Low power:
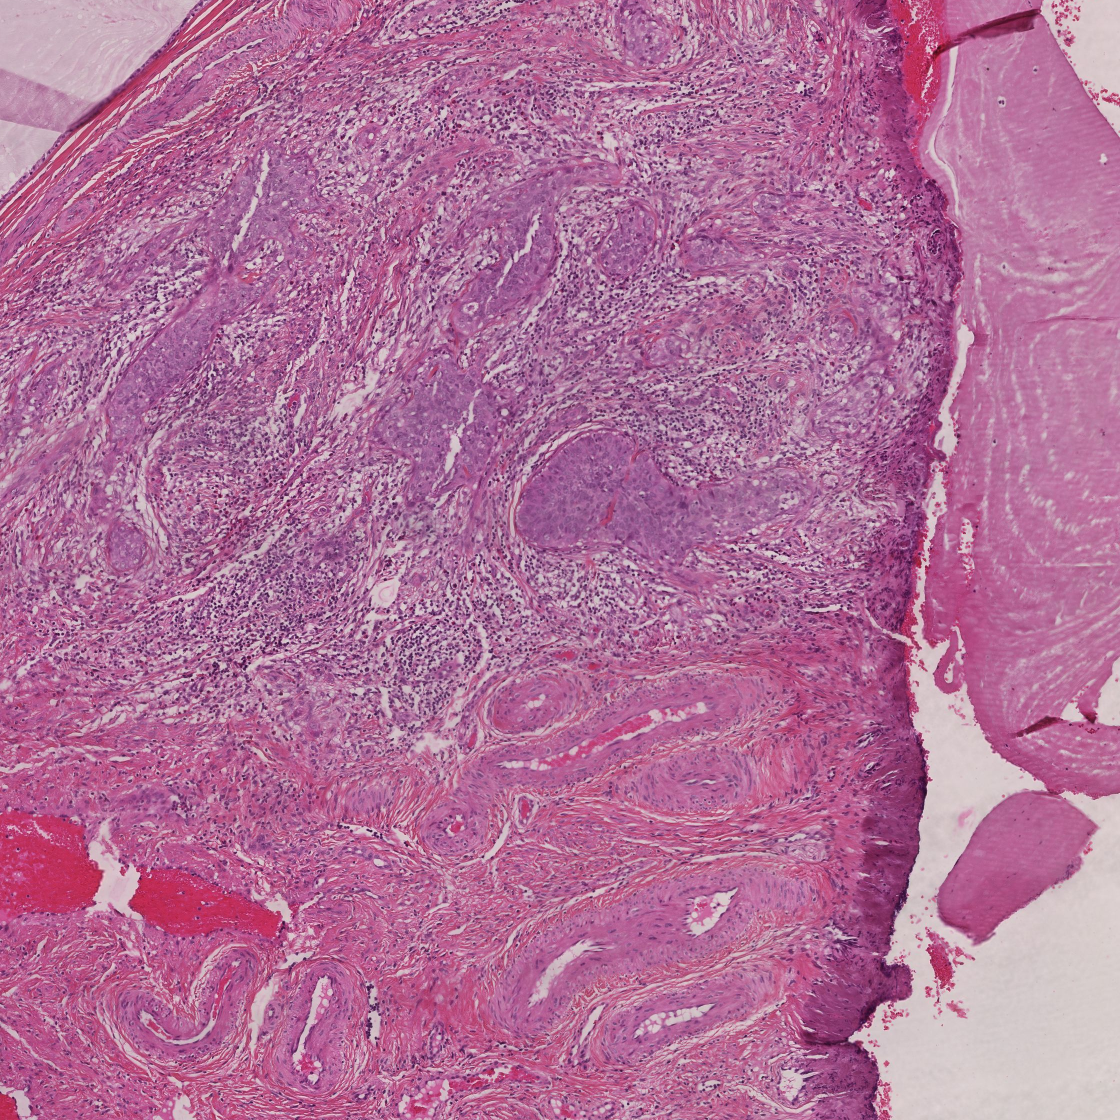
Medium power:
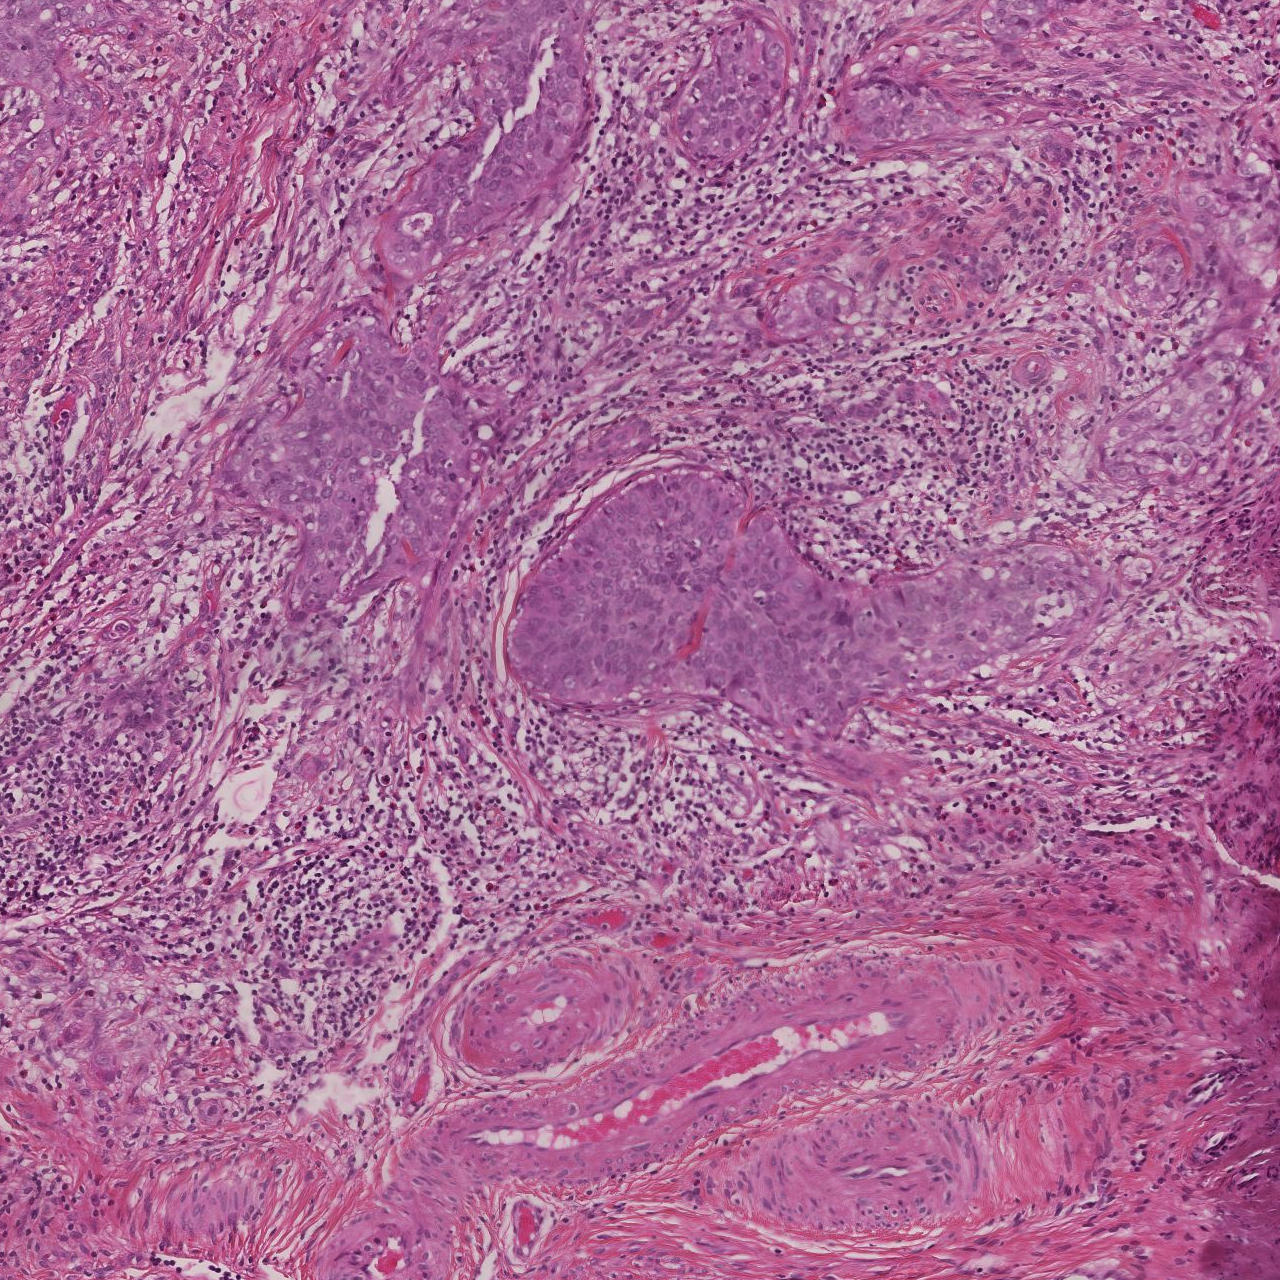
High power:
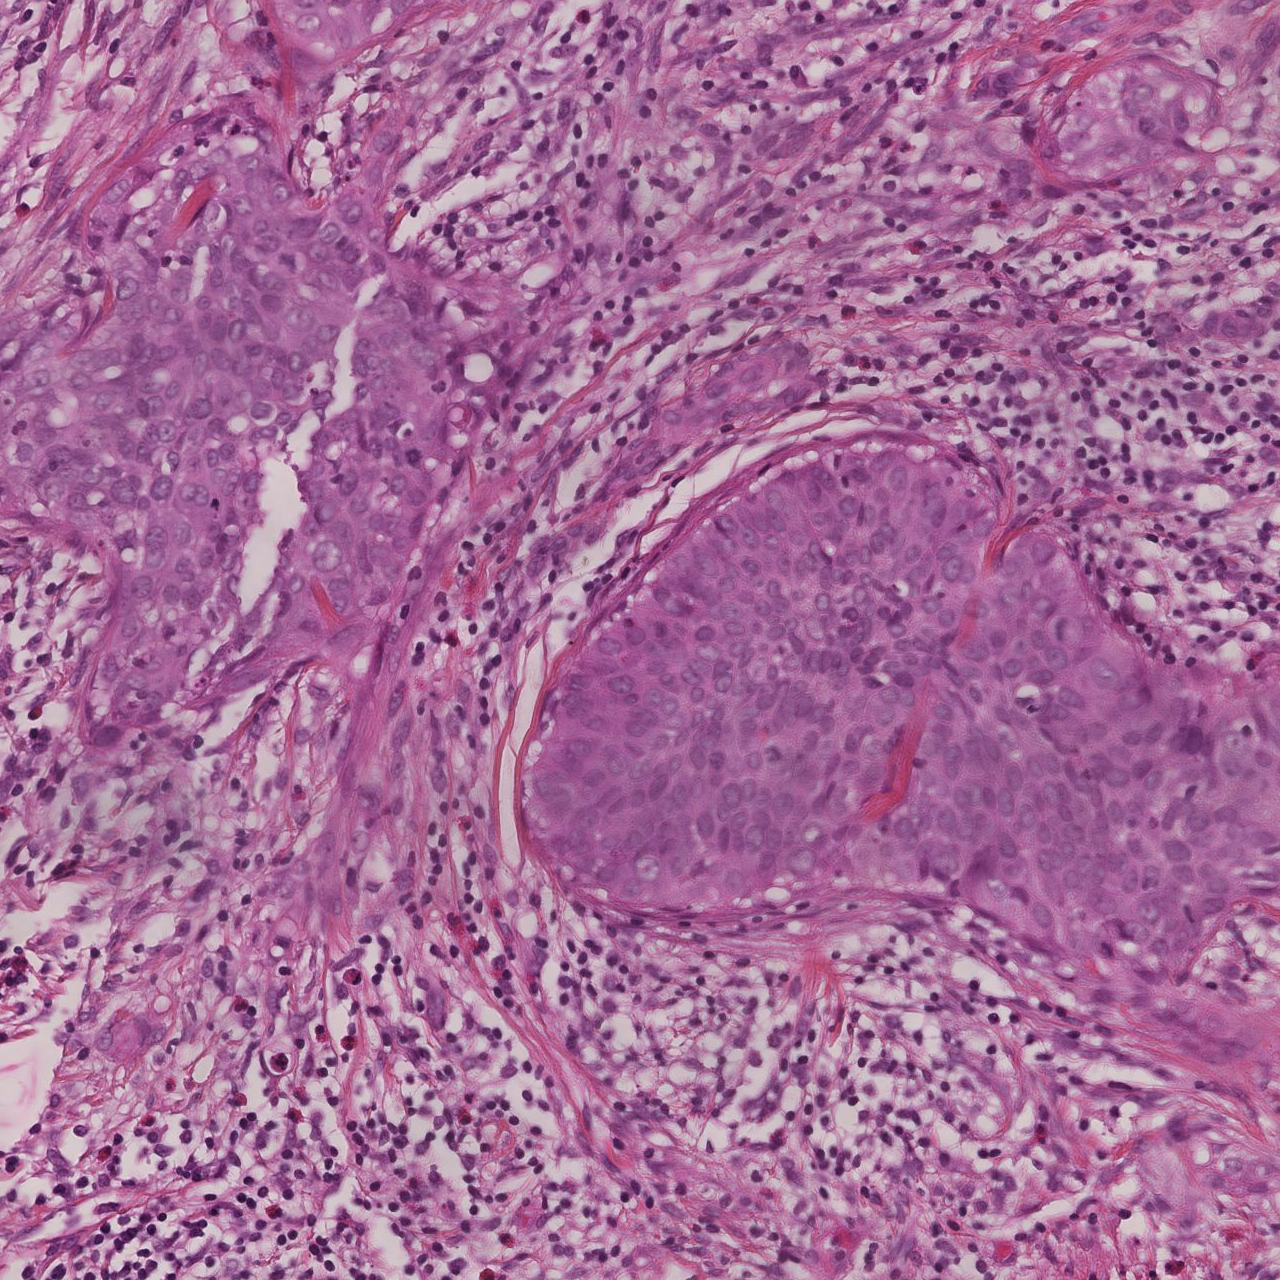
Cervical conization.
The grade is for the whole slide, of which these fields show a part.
Slide grade: invasive cancer (squamous carcinoma).